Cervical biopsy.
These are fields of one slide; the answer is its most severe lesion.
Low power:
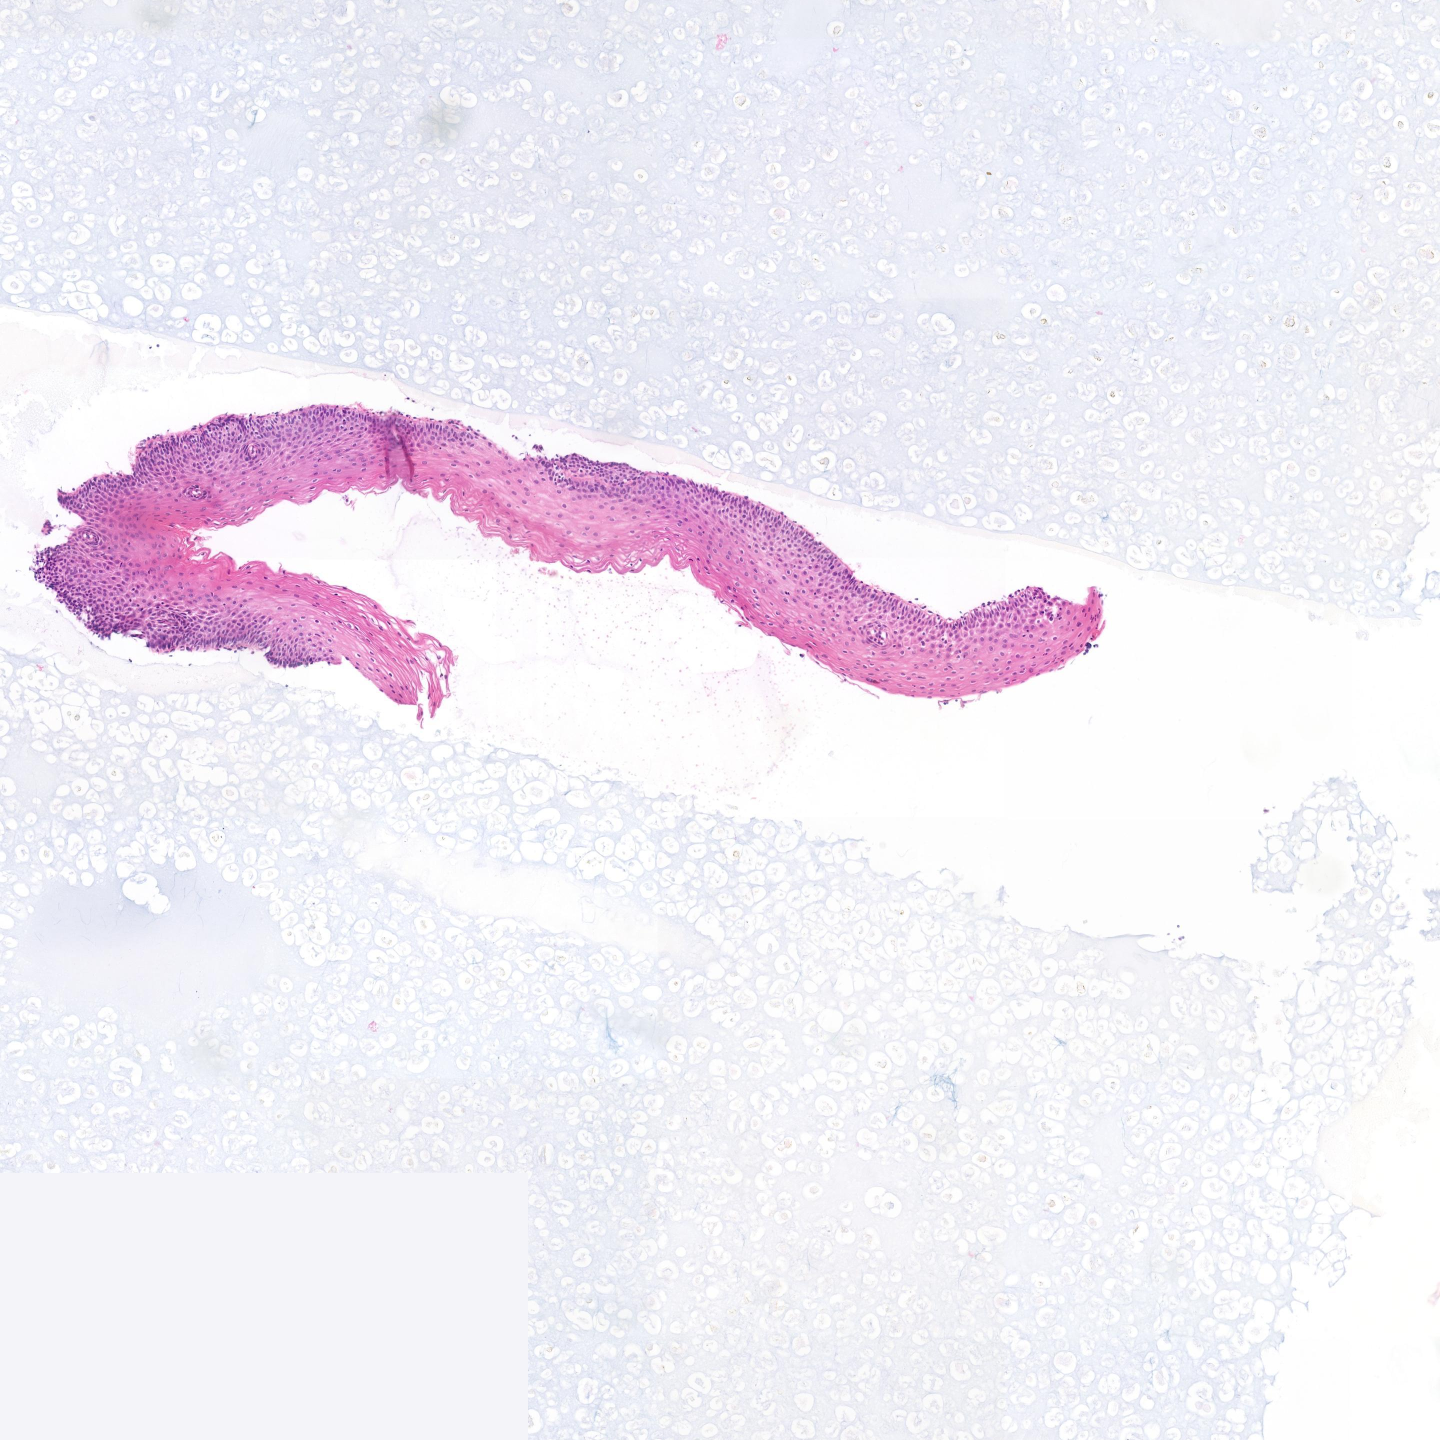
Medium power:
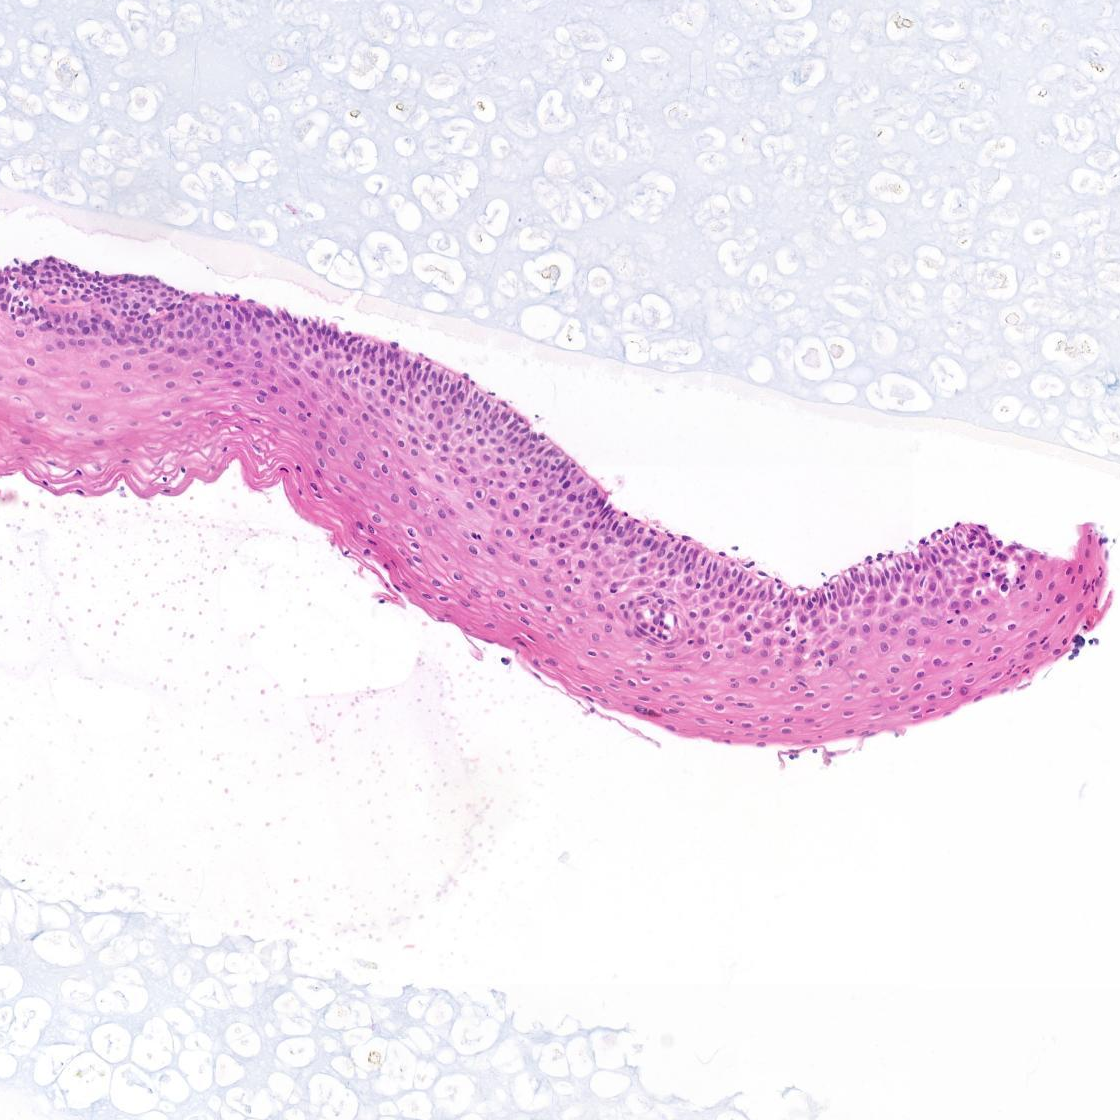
Benign.